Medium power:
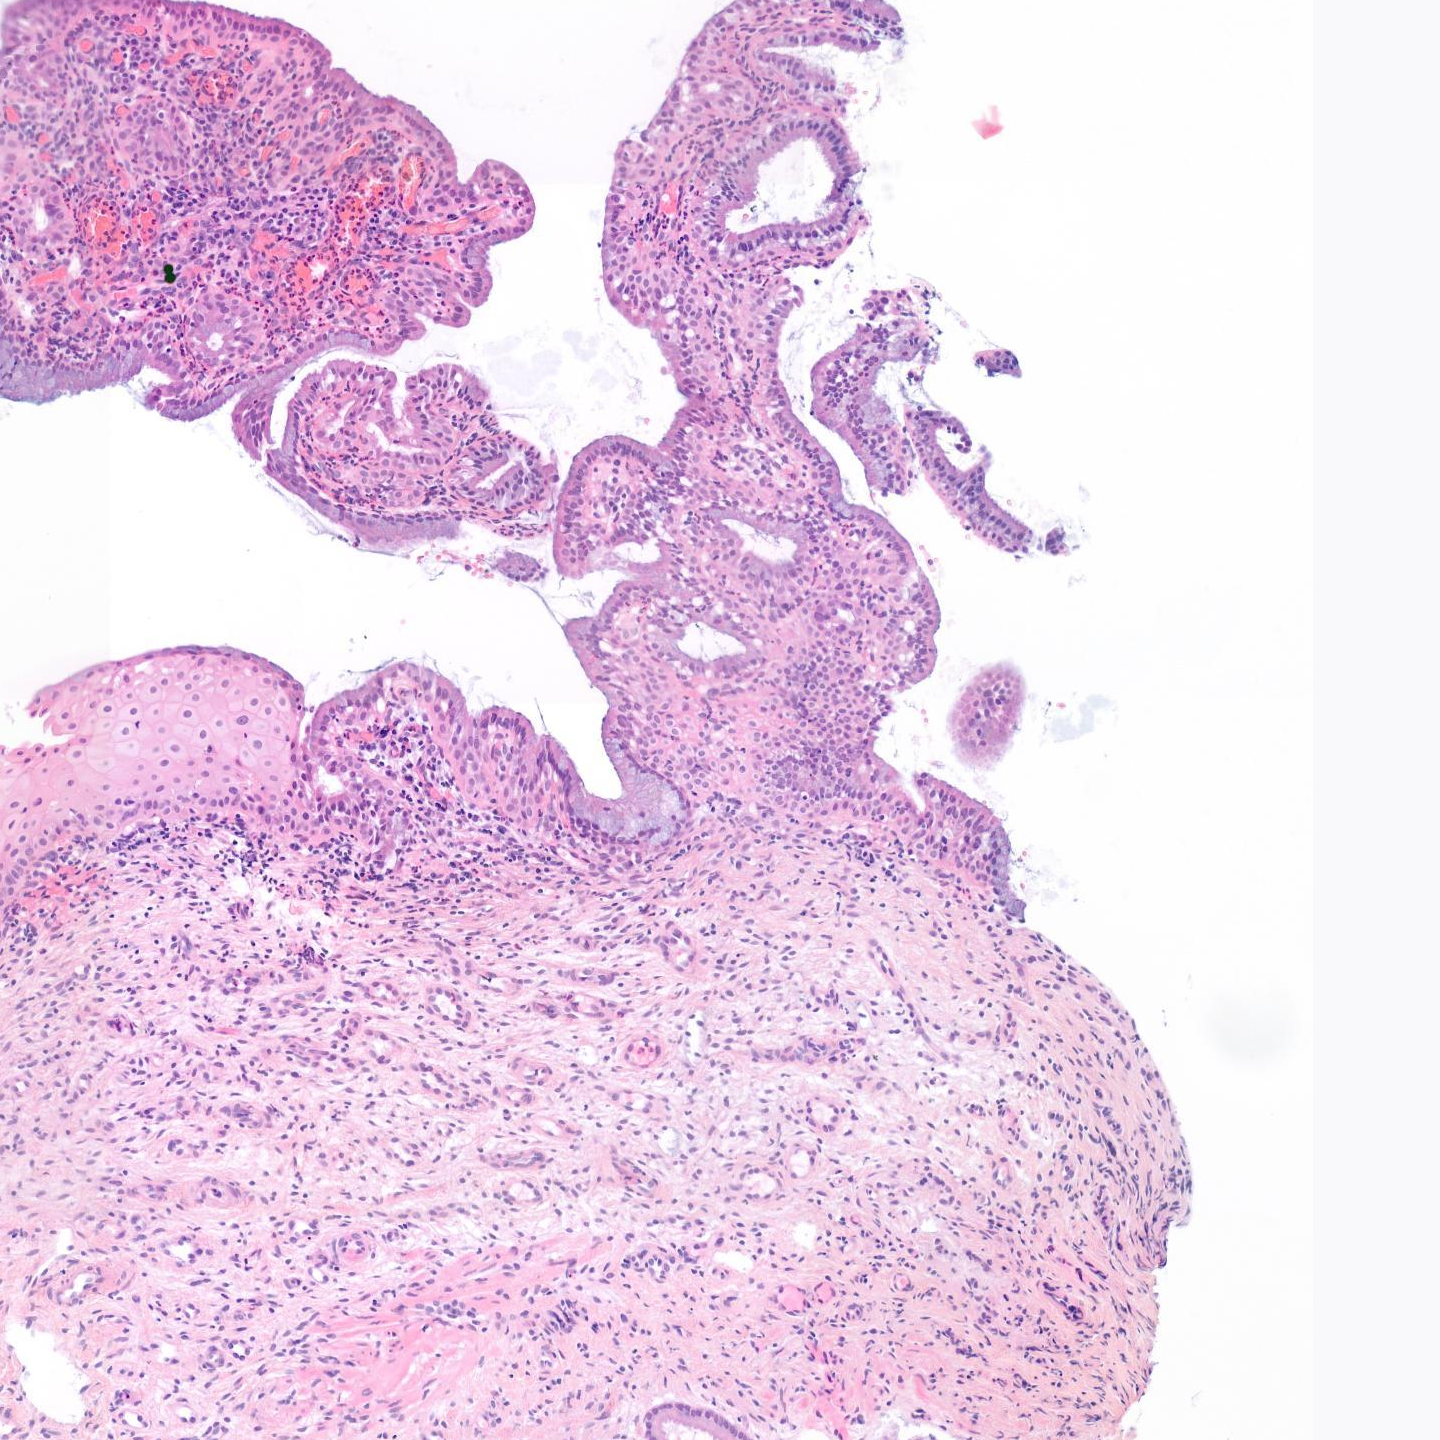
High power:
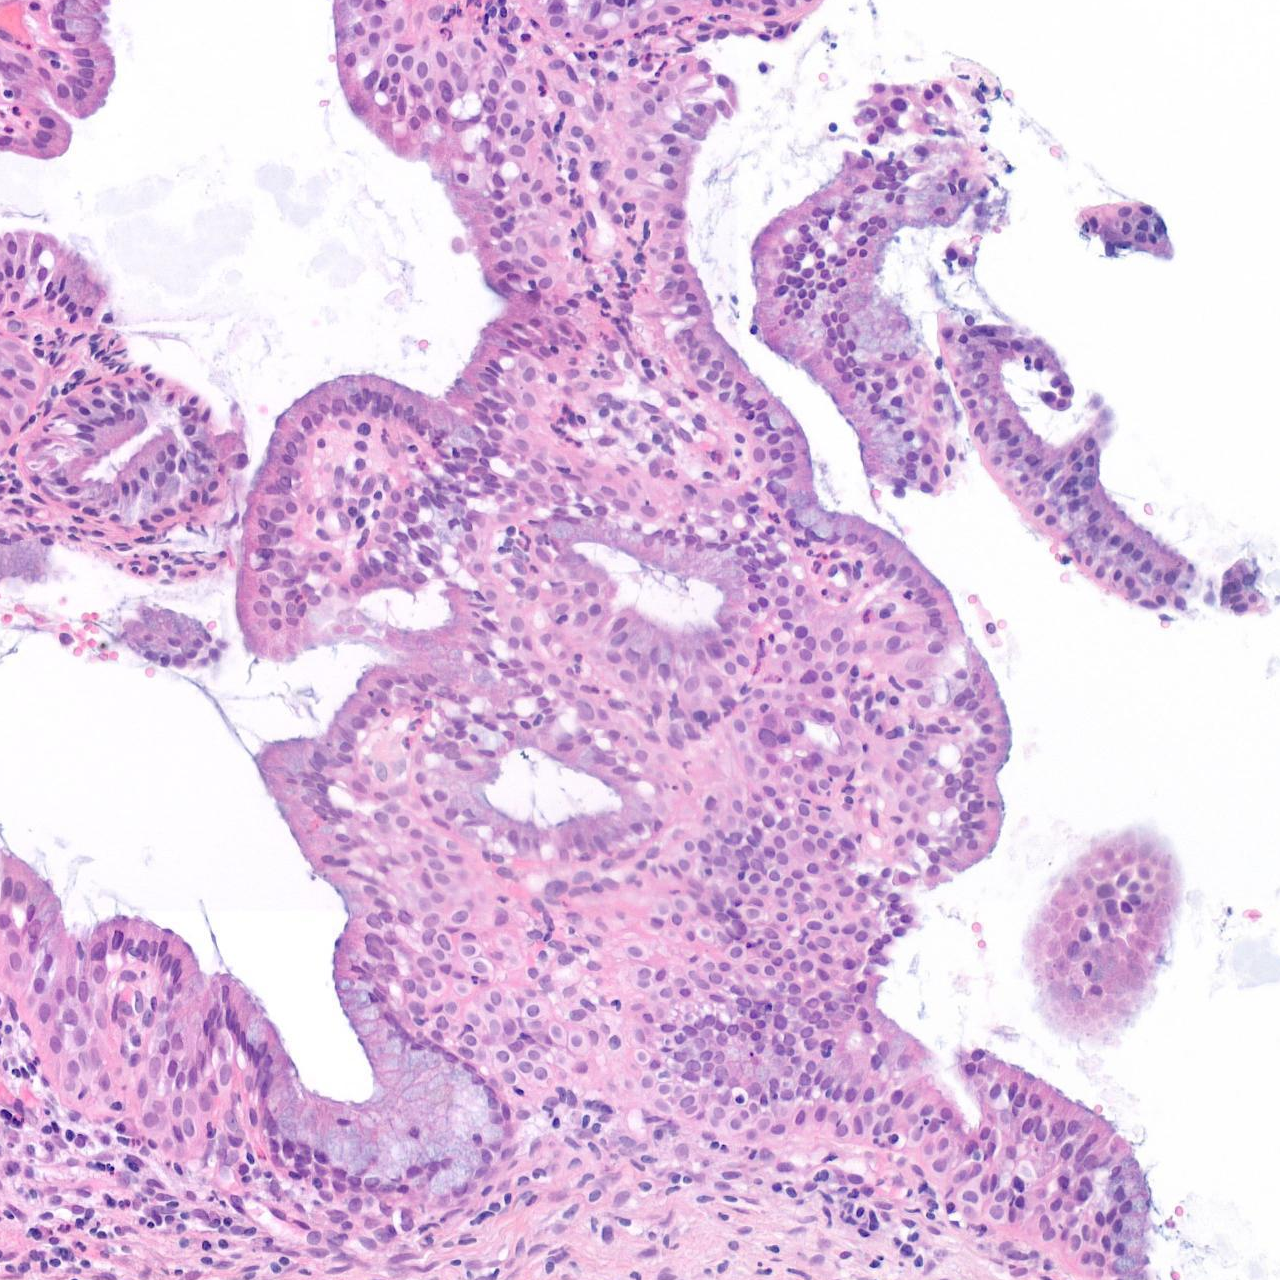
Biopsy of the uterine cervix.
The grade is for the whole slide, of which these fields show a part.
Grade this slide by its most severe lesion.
Slide grade: benign.